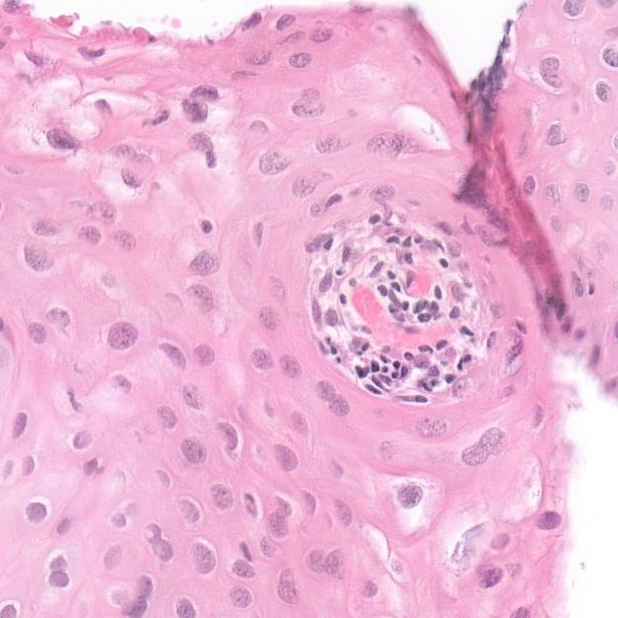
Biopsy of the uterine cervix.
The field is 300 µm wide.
Low-grade squamous intraepithelial lesion.